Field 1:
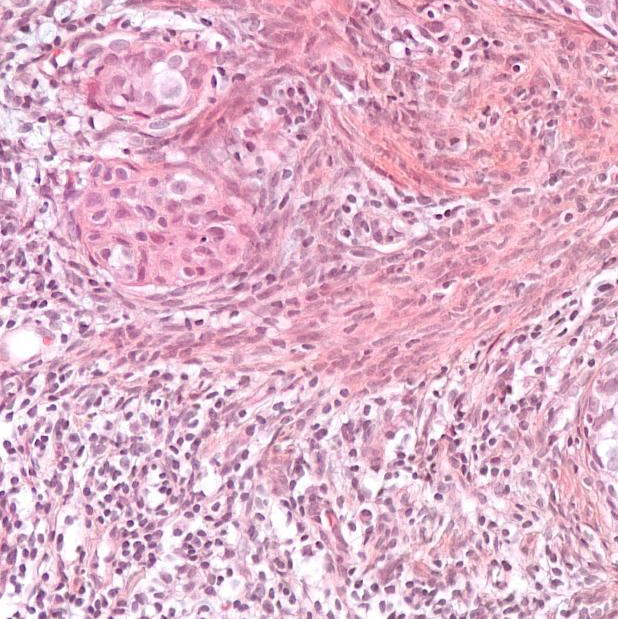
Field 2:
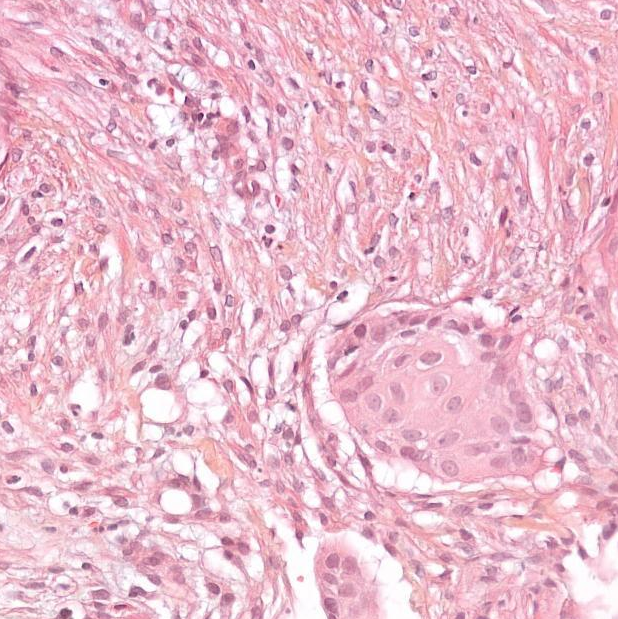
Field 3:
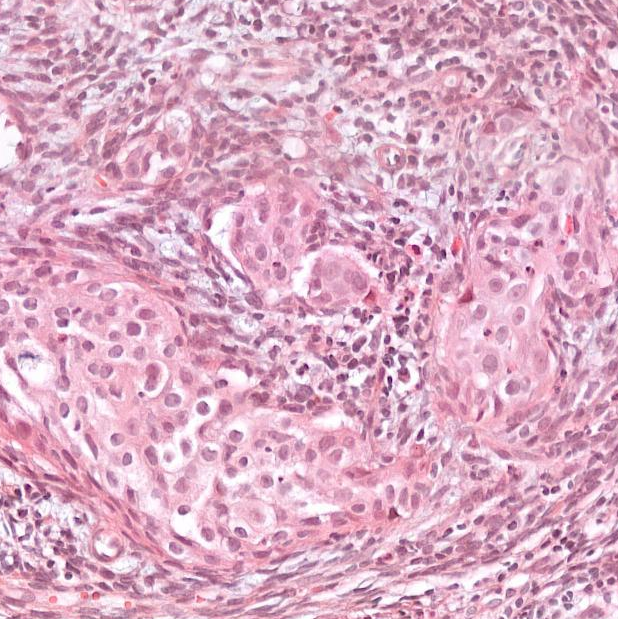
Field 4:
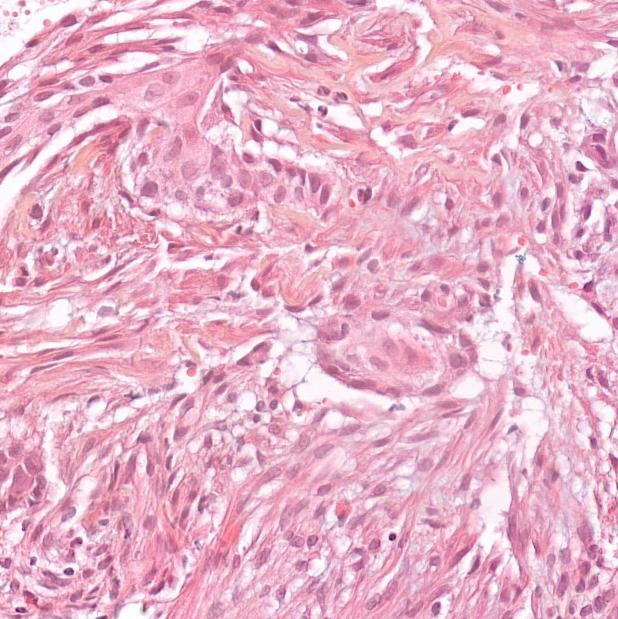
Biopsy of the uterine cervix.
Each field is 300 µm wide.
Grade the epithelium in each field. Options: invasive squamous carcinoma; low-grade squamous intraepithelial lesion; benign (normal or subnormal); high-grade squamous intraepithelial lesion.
Field 1: invasive squamous carcinoma.
Field 2: invasive squamous carcinoma.
Field 3: invasive squamous carcinoma.
Field 4: invasive squamous carcinoma.